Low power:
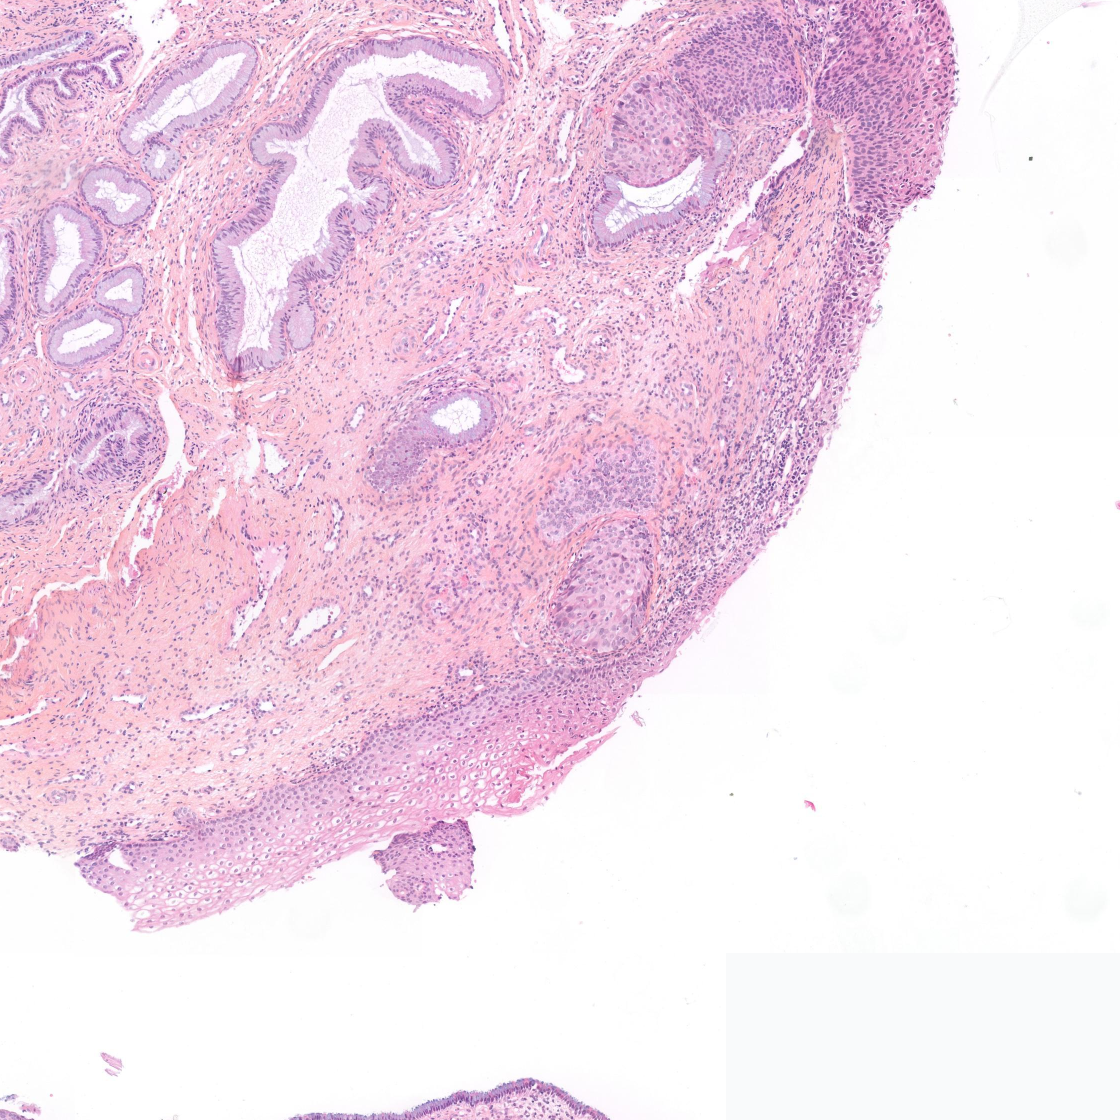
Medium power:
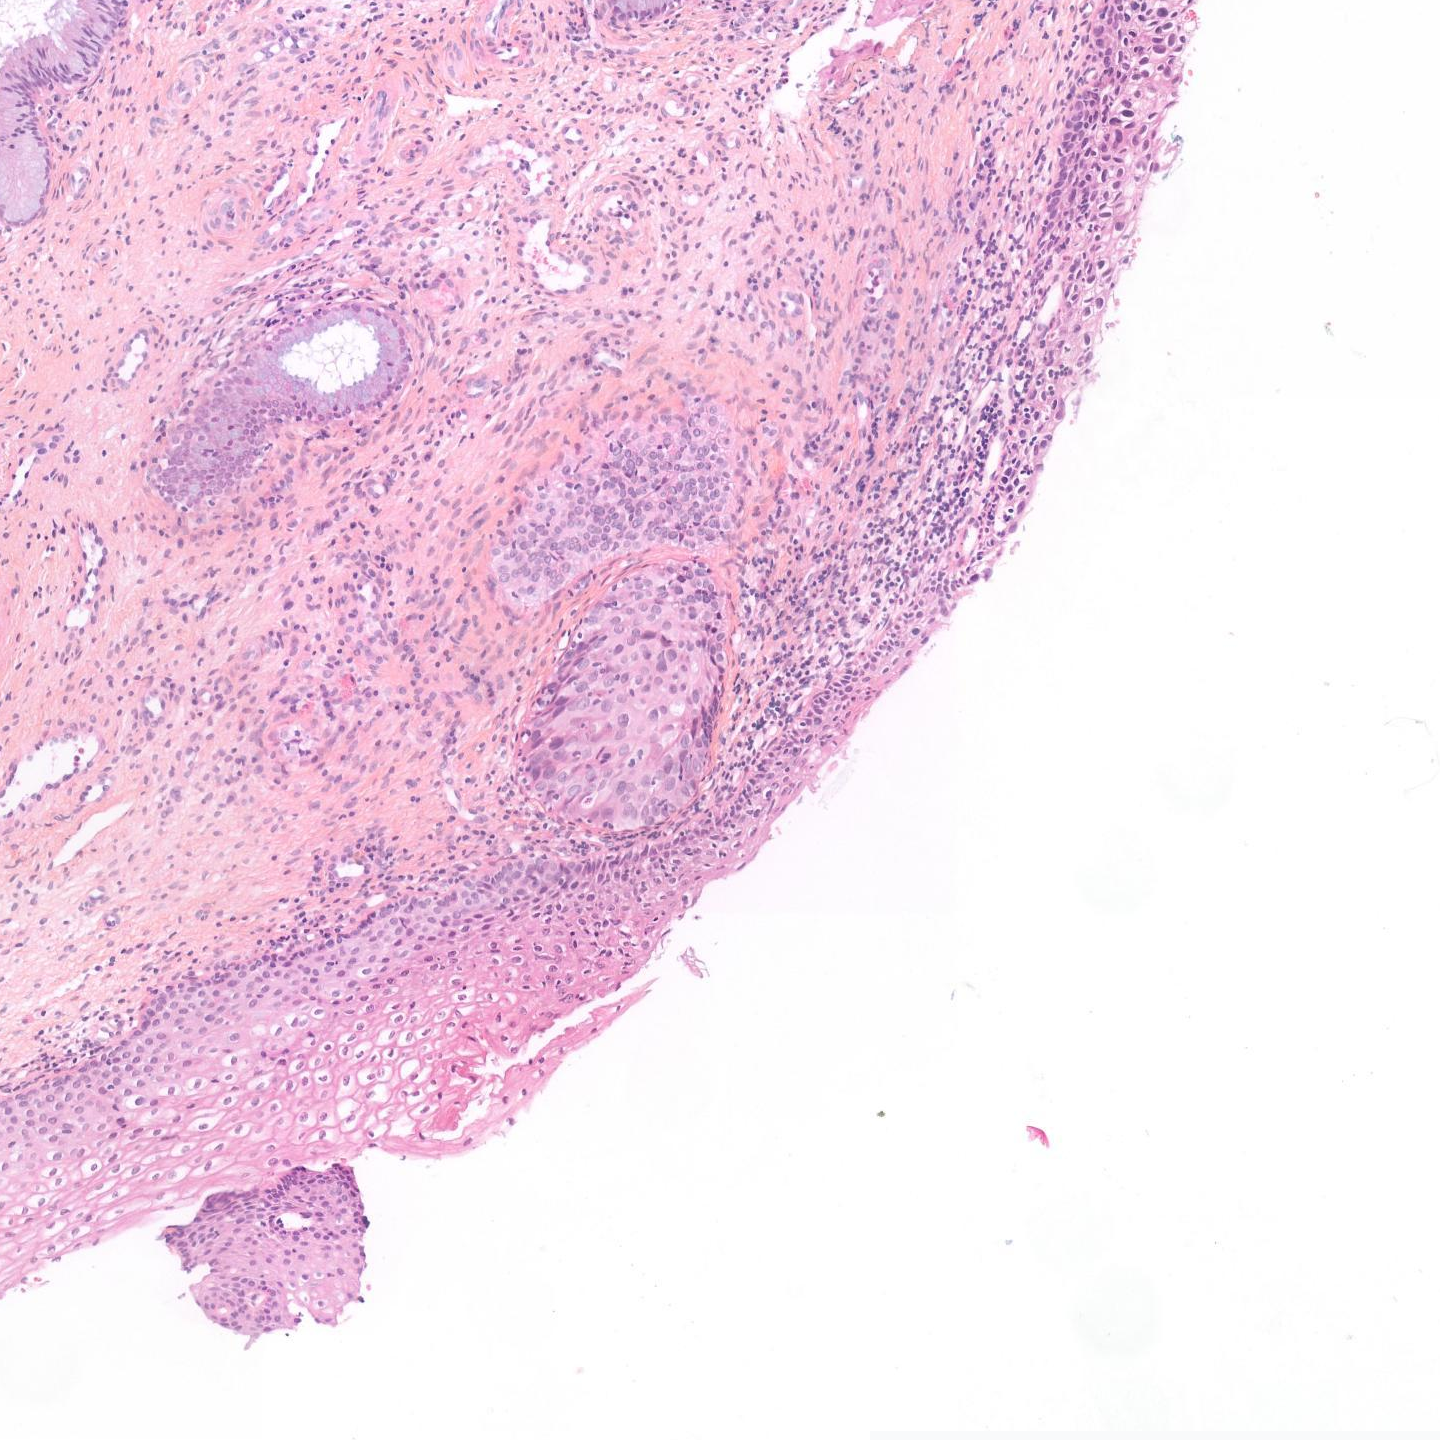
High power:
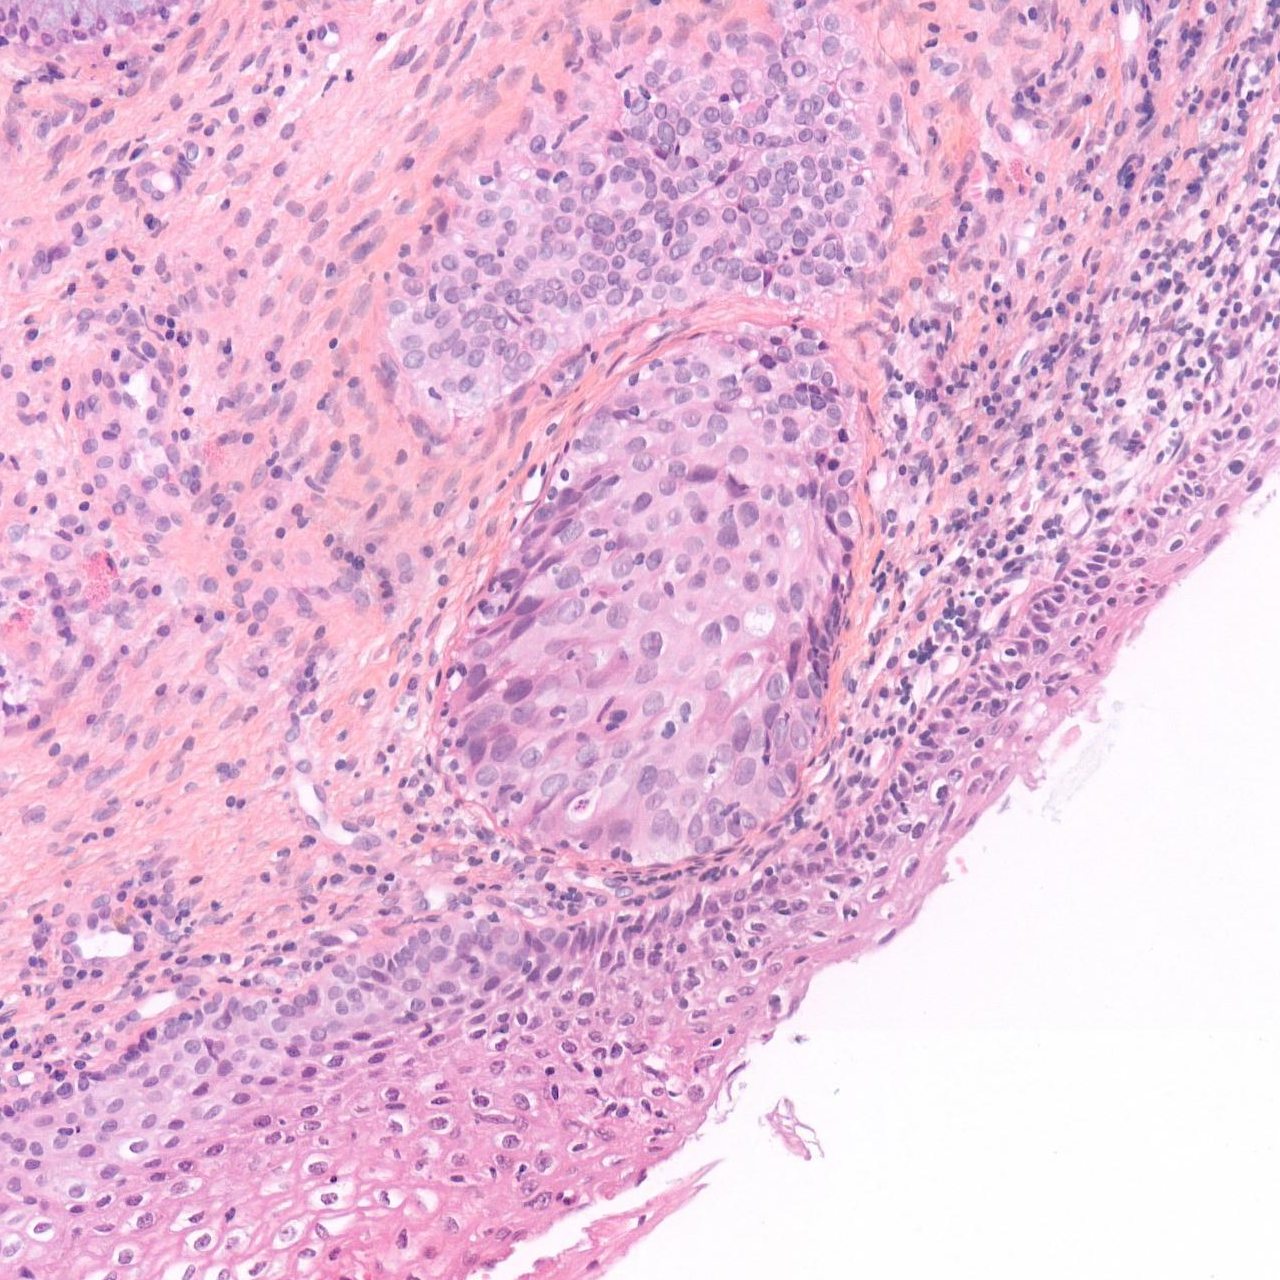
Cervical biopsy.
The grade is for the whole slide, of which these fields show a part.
Slide grade: high-grade squamous intraepithelial lesion.